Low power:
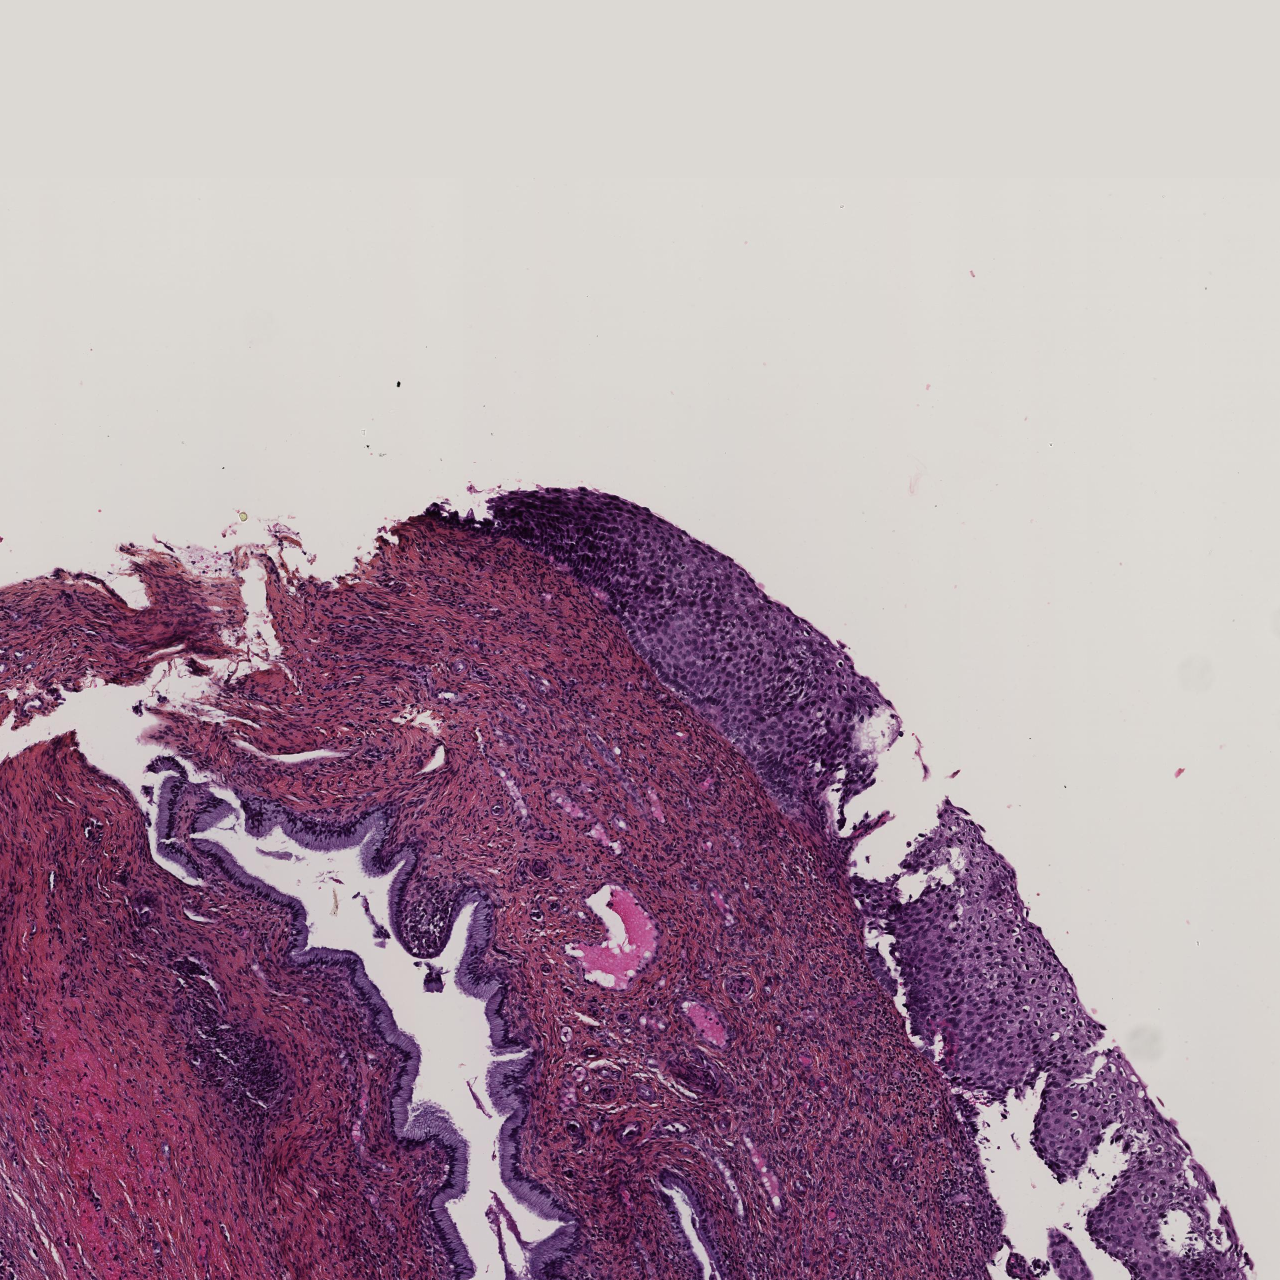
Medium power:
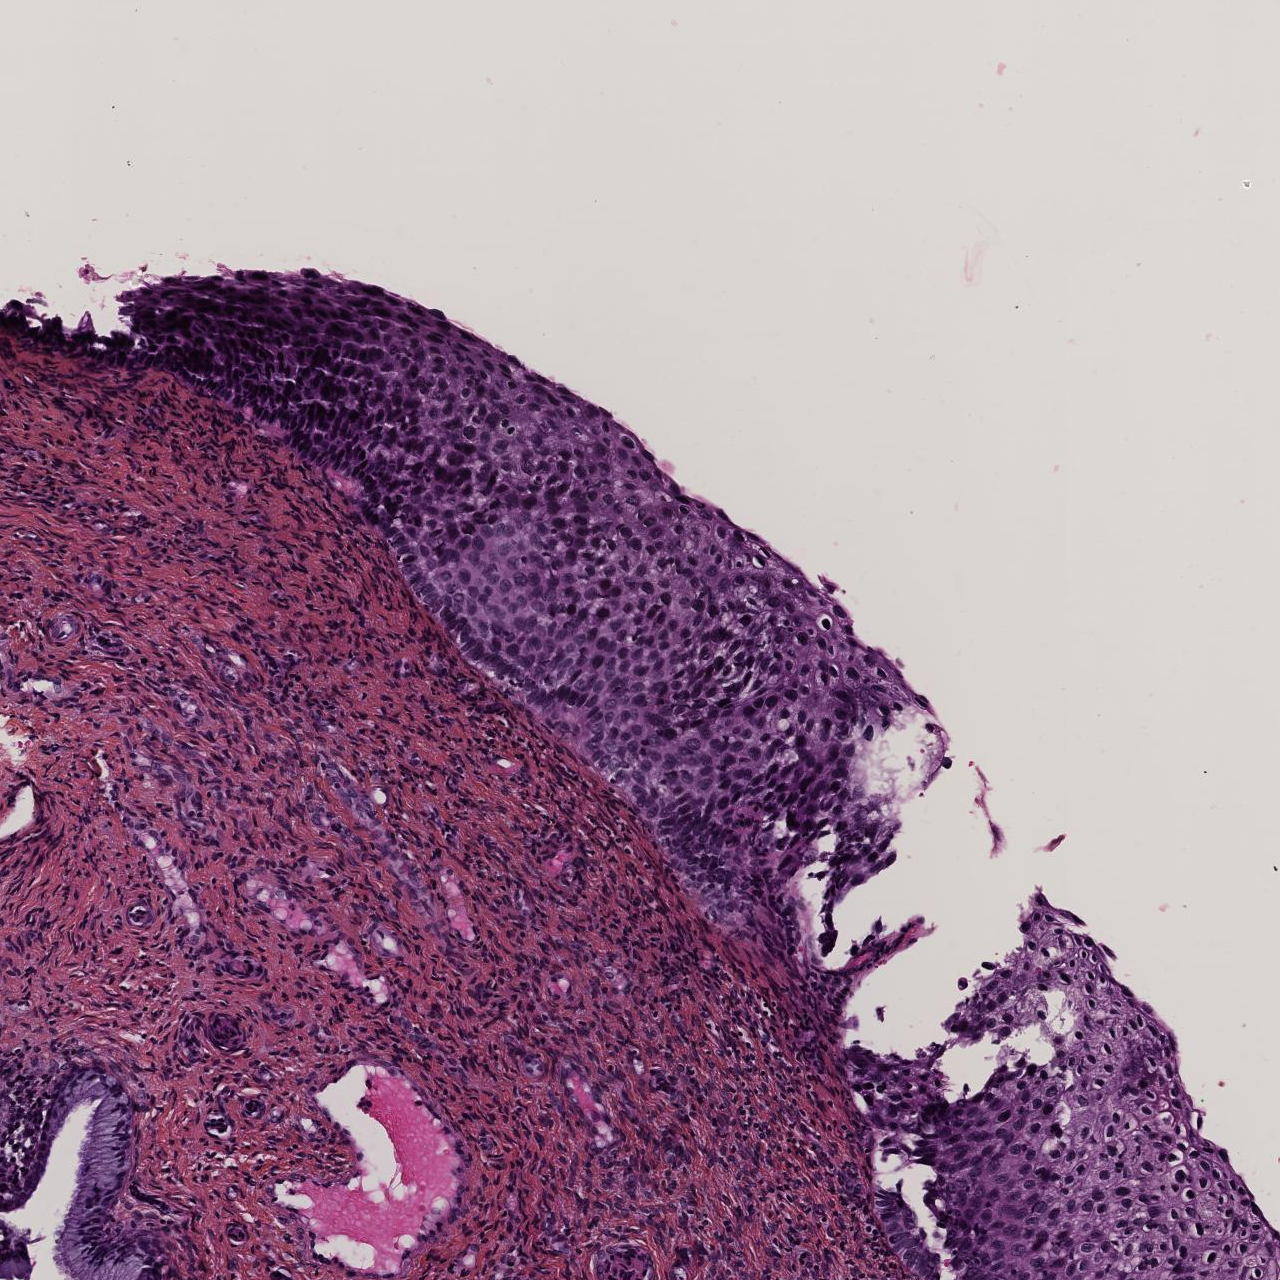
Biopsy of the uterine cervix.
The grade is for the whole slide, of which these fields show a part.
Most severe finding on the slide: high-grade squamous intraepithelial lesion.